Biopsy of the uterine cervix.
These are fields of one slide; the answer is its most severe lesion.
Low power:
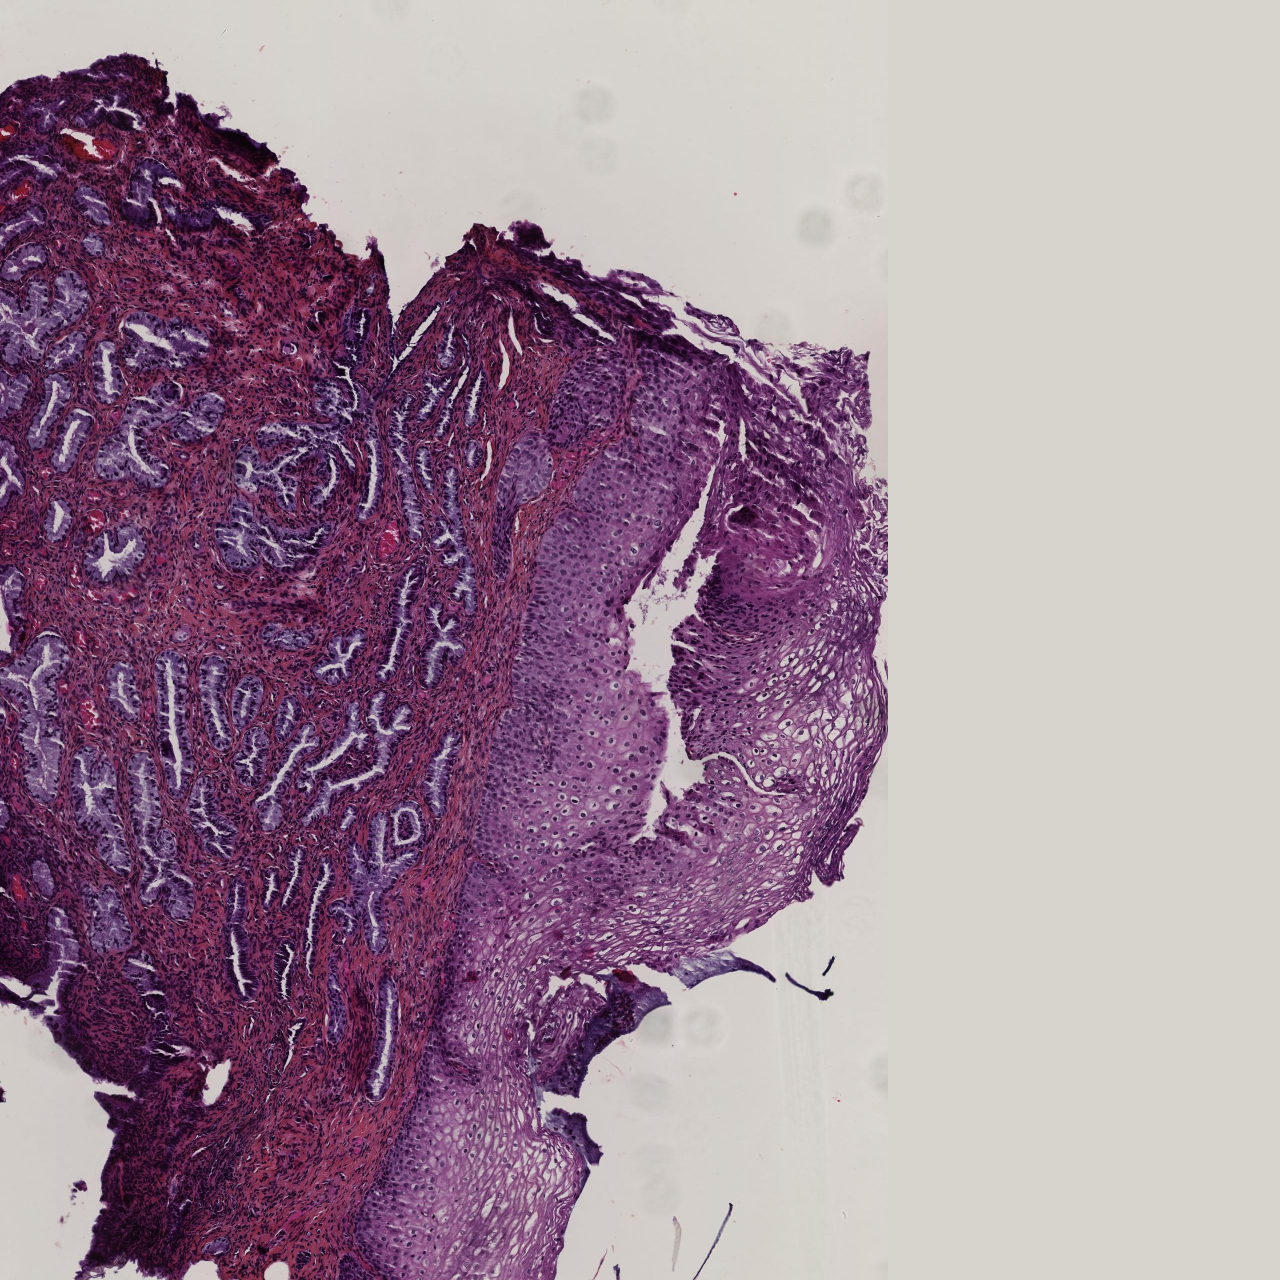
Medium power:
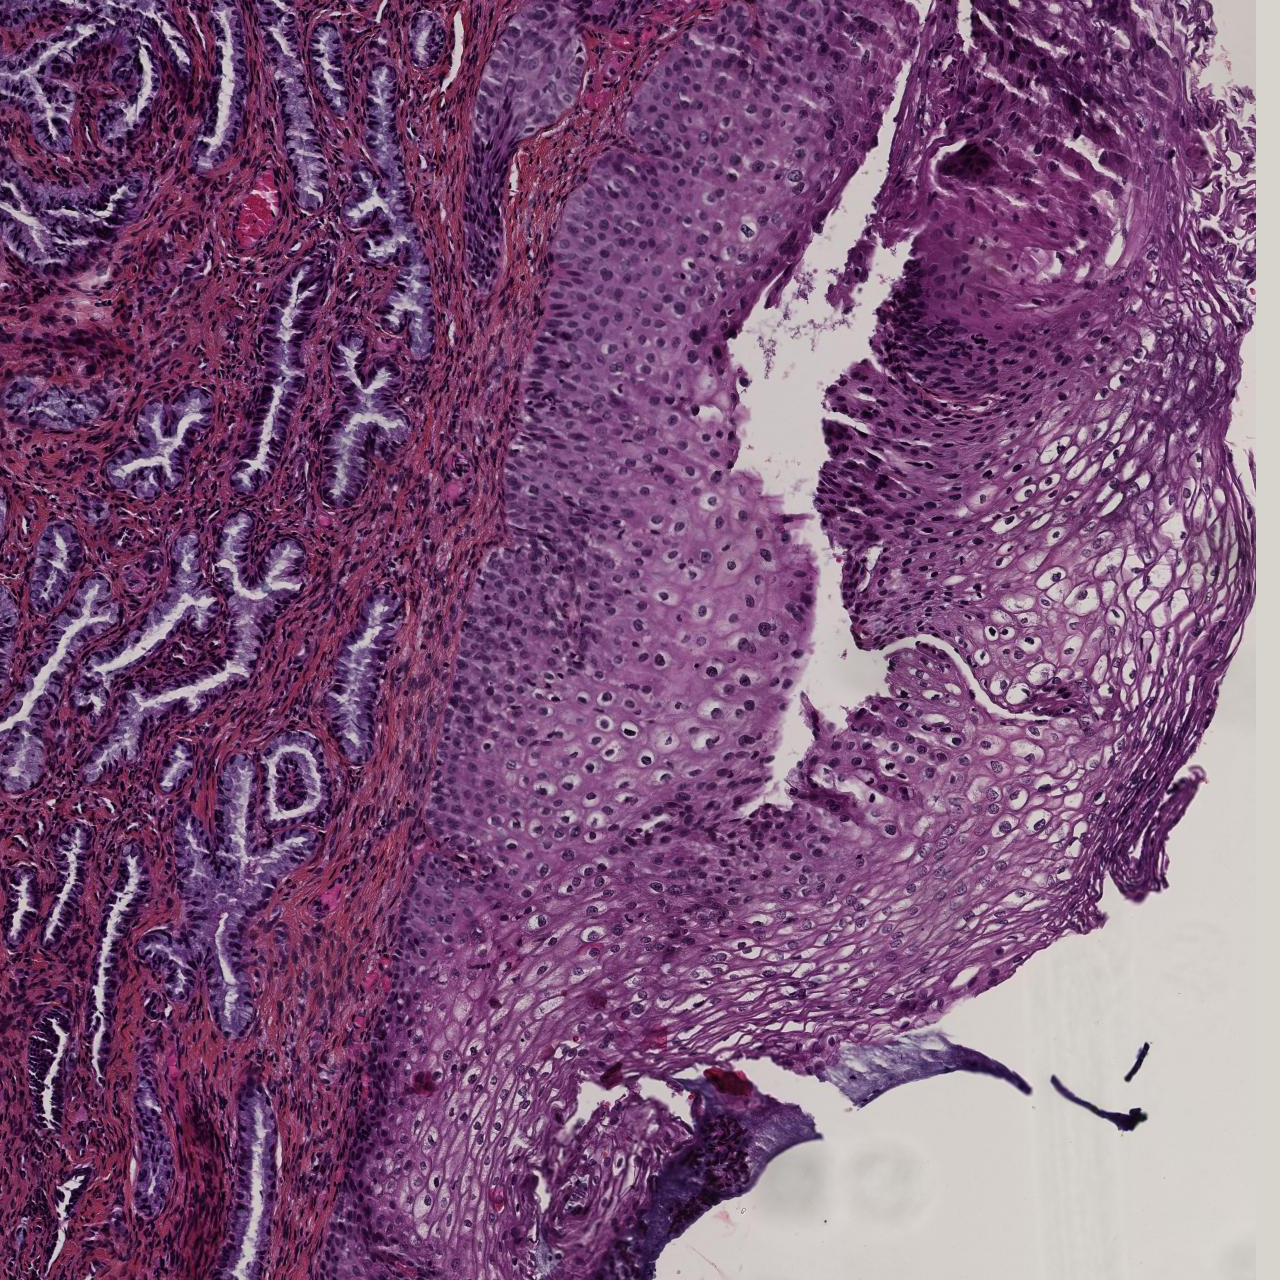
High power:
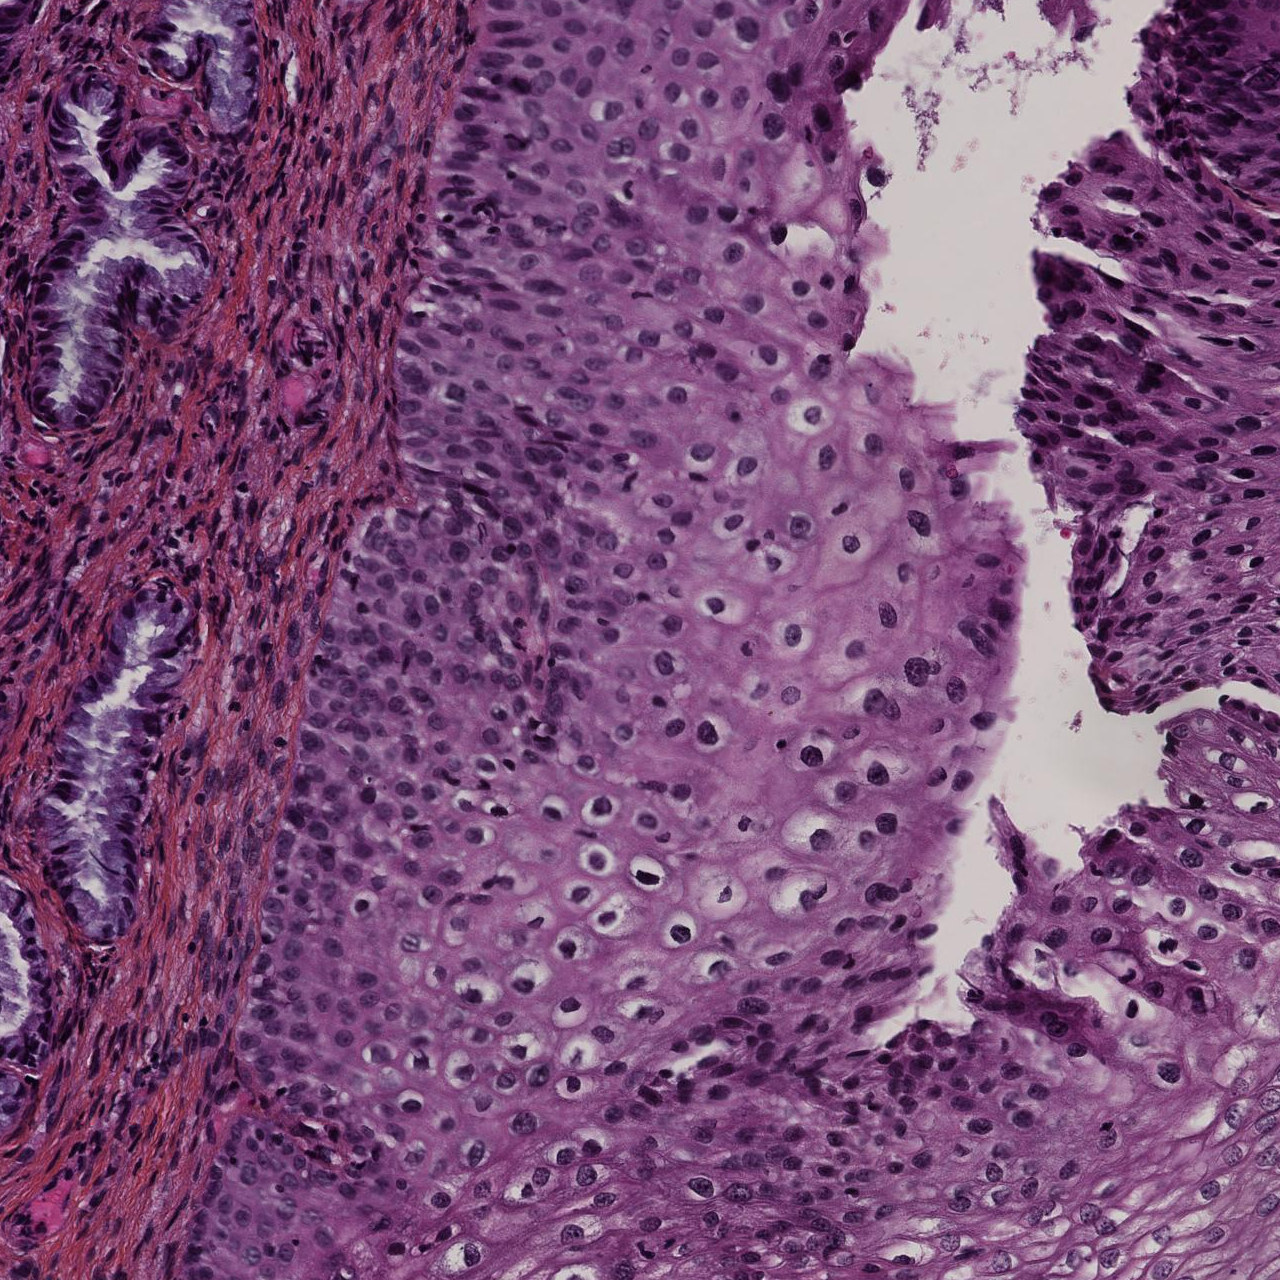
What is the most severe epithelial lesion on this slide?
LSIL (low-grade squamous intraepithelial lesion).